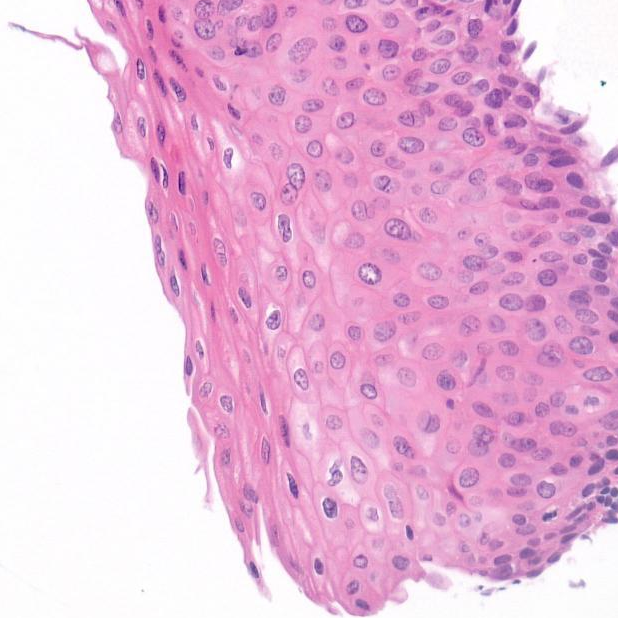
Cervical biopsy.
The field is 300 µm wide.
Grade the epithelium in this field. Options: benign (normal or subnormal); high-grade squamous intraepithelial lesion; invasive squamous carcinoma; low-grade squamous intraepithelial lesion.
Low-grade squamous intraepithelial lesion.